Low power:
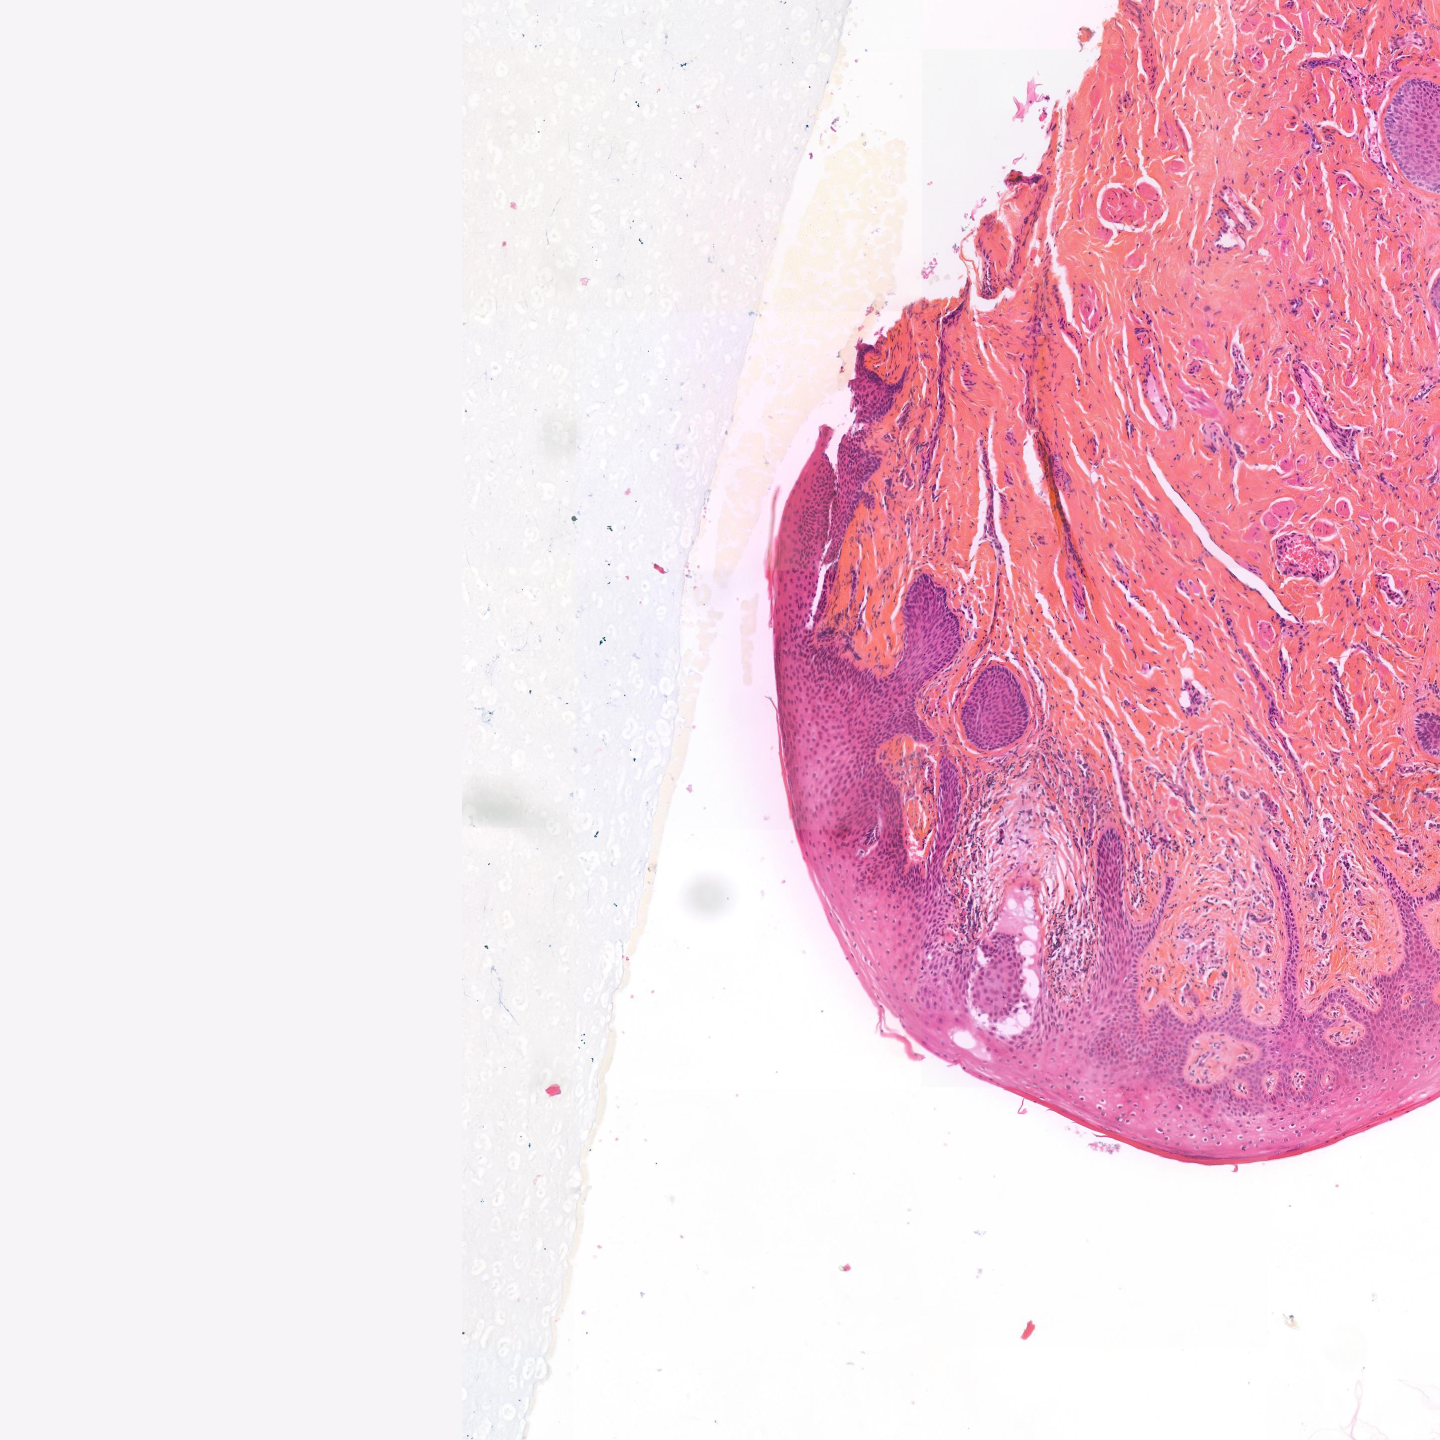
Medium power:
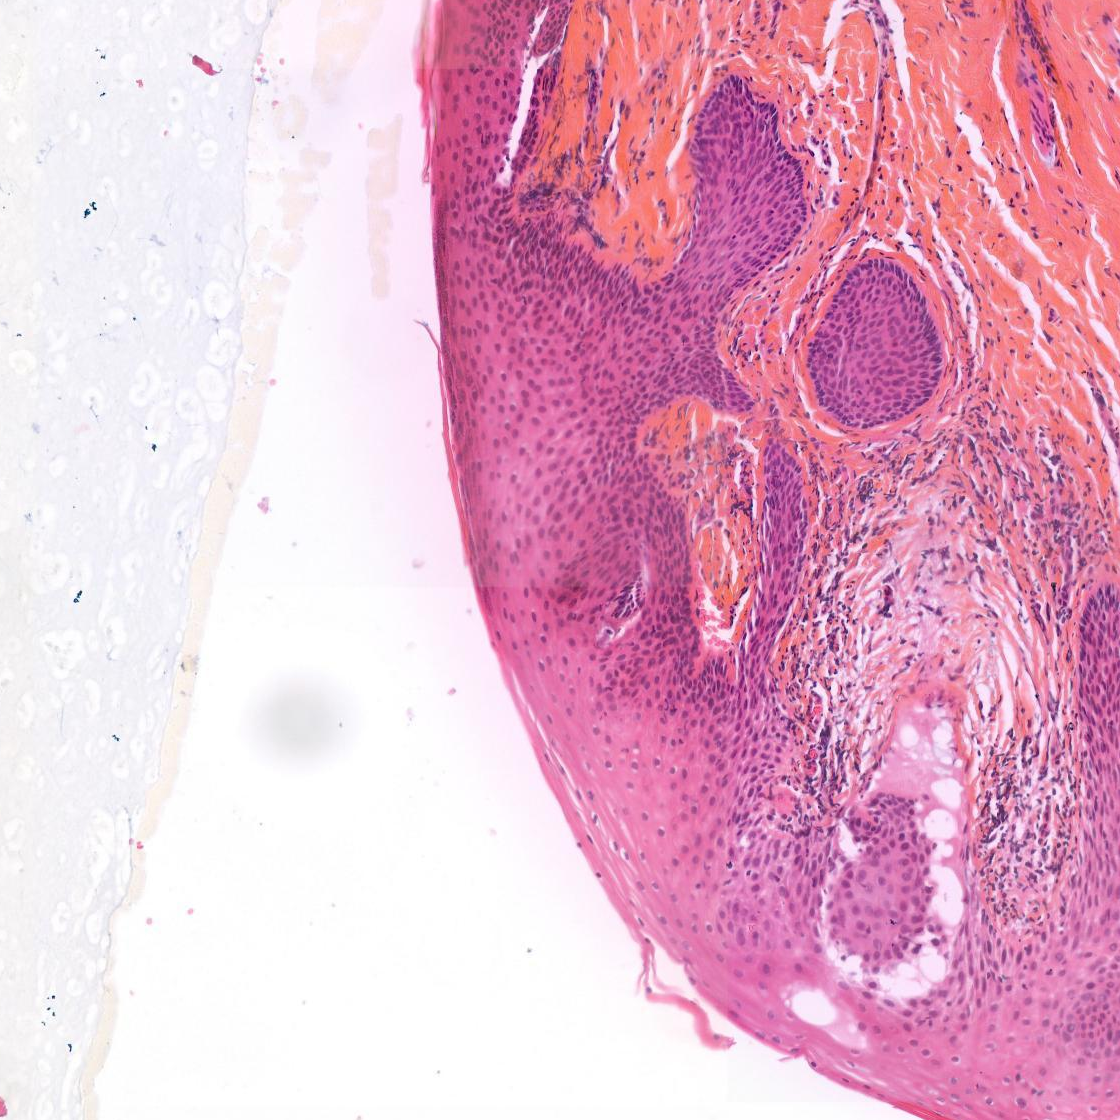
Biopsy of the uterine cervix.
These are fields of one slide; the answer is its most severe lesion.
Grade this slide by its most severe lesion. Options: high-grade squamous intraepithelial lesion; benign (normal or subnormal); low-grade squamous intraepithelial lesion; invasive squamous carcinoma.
Benign (normal or subnormal).